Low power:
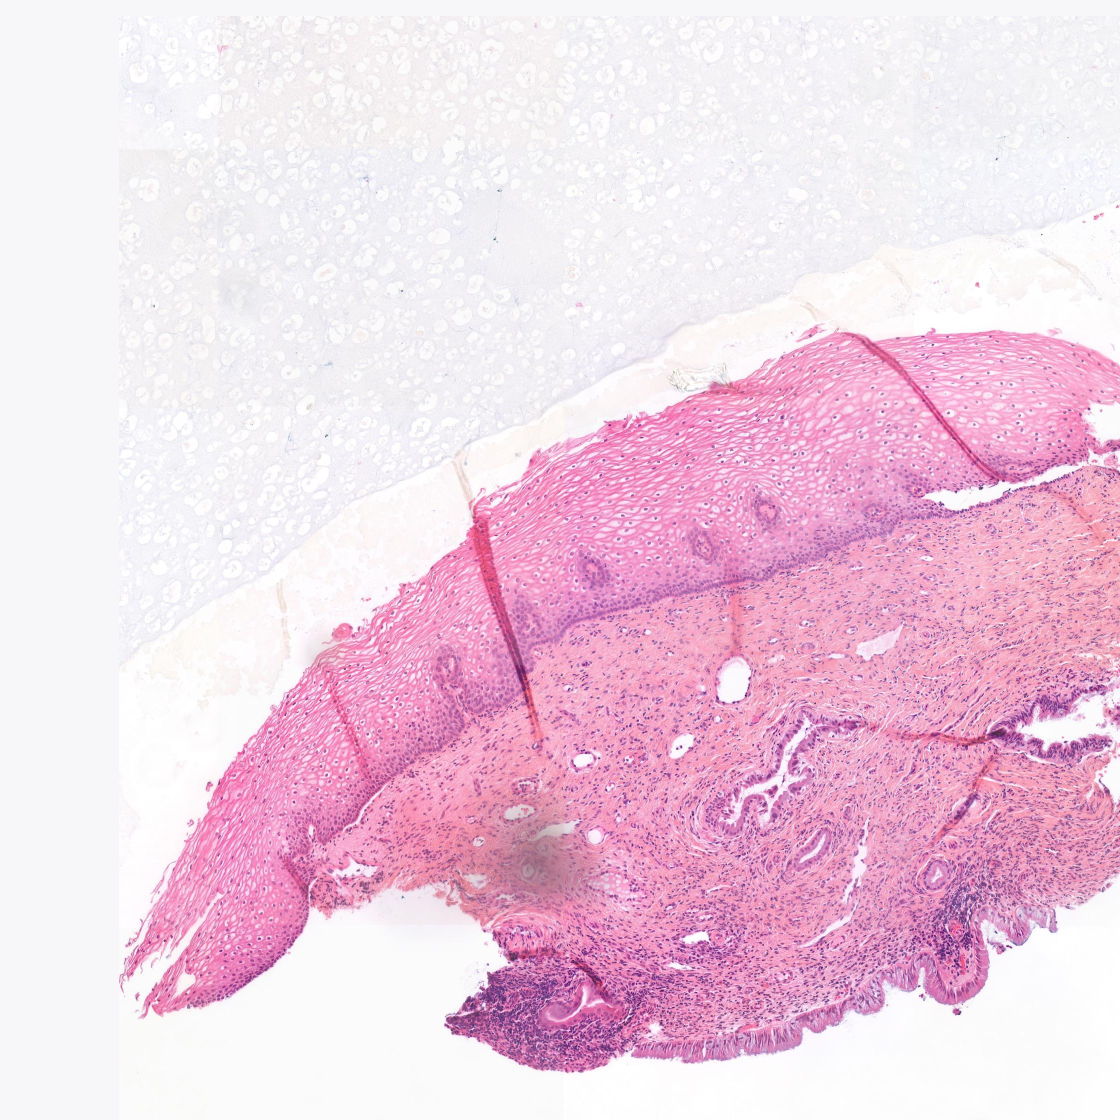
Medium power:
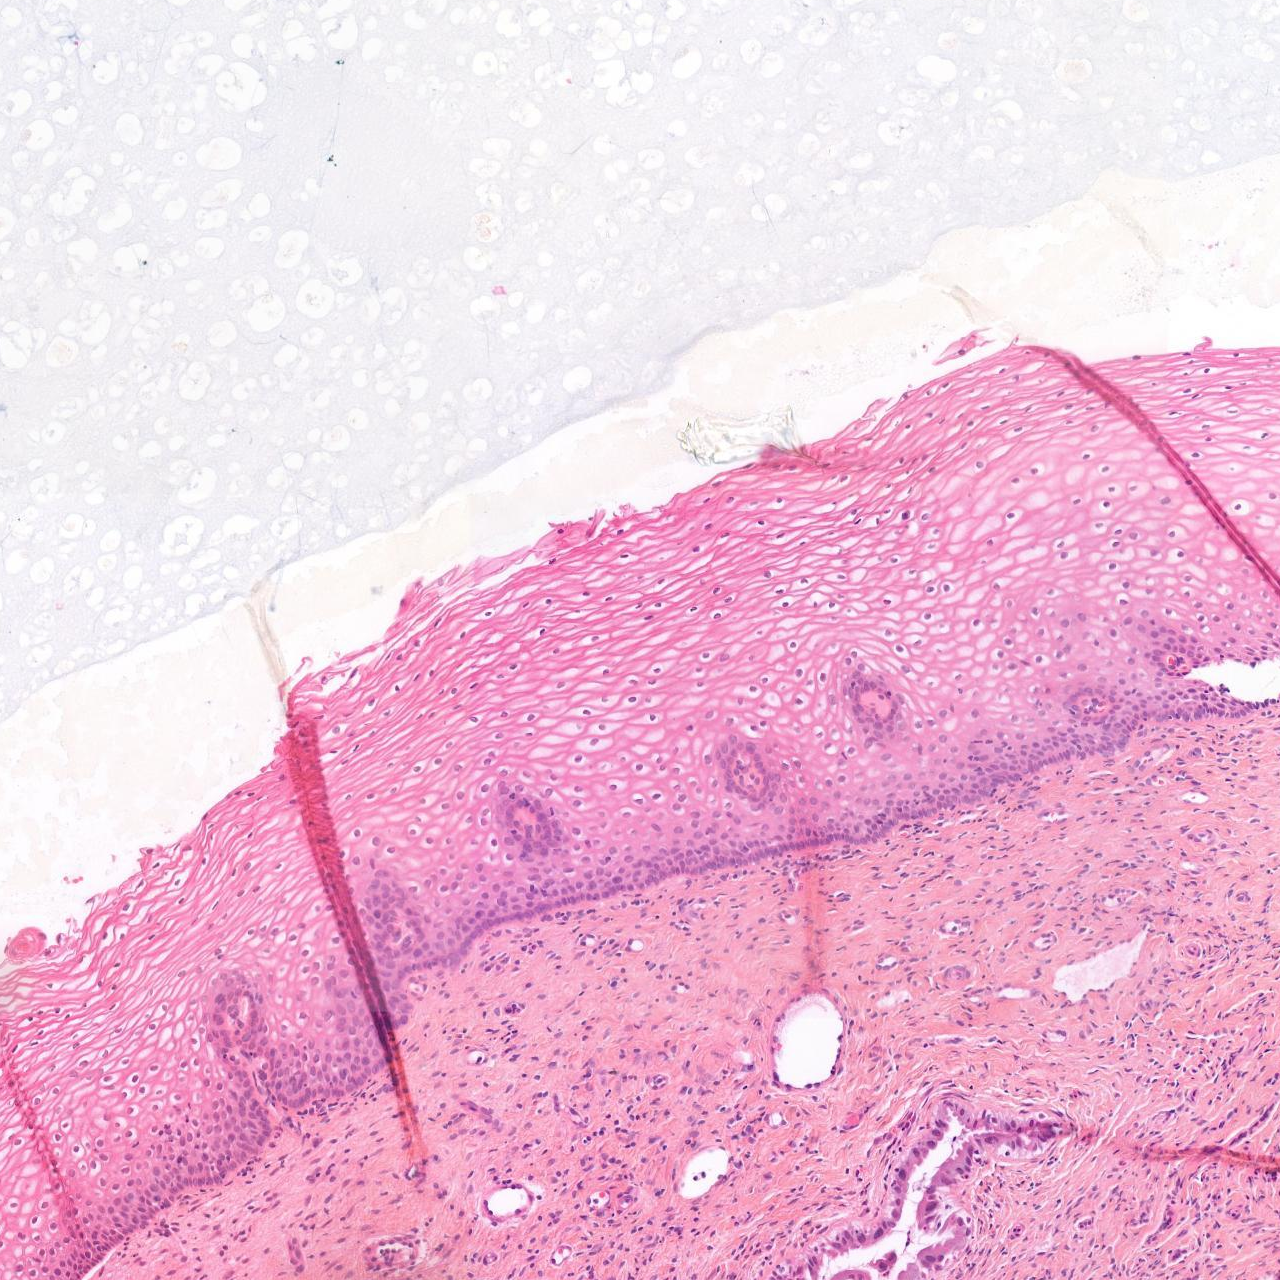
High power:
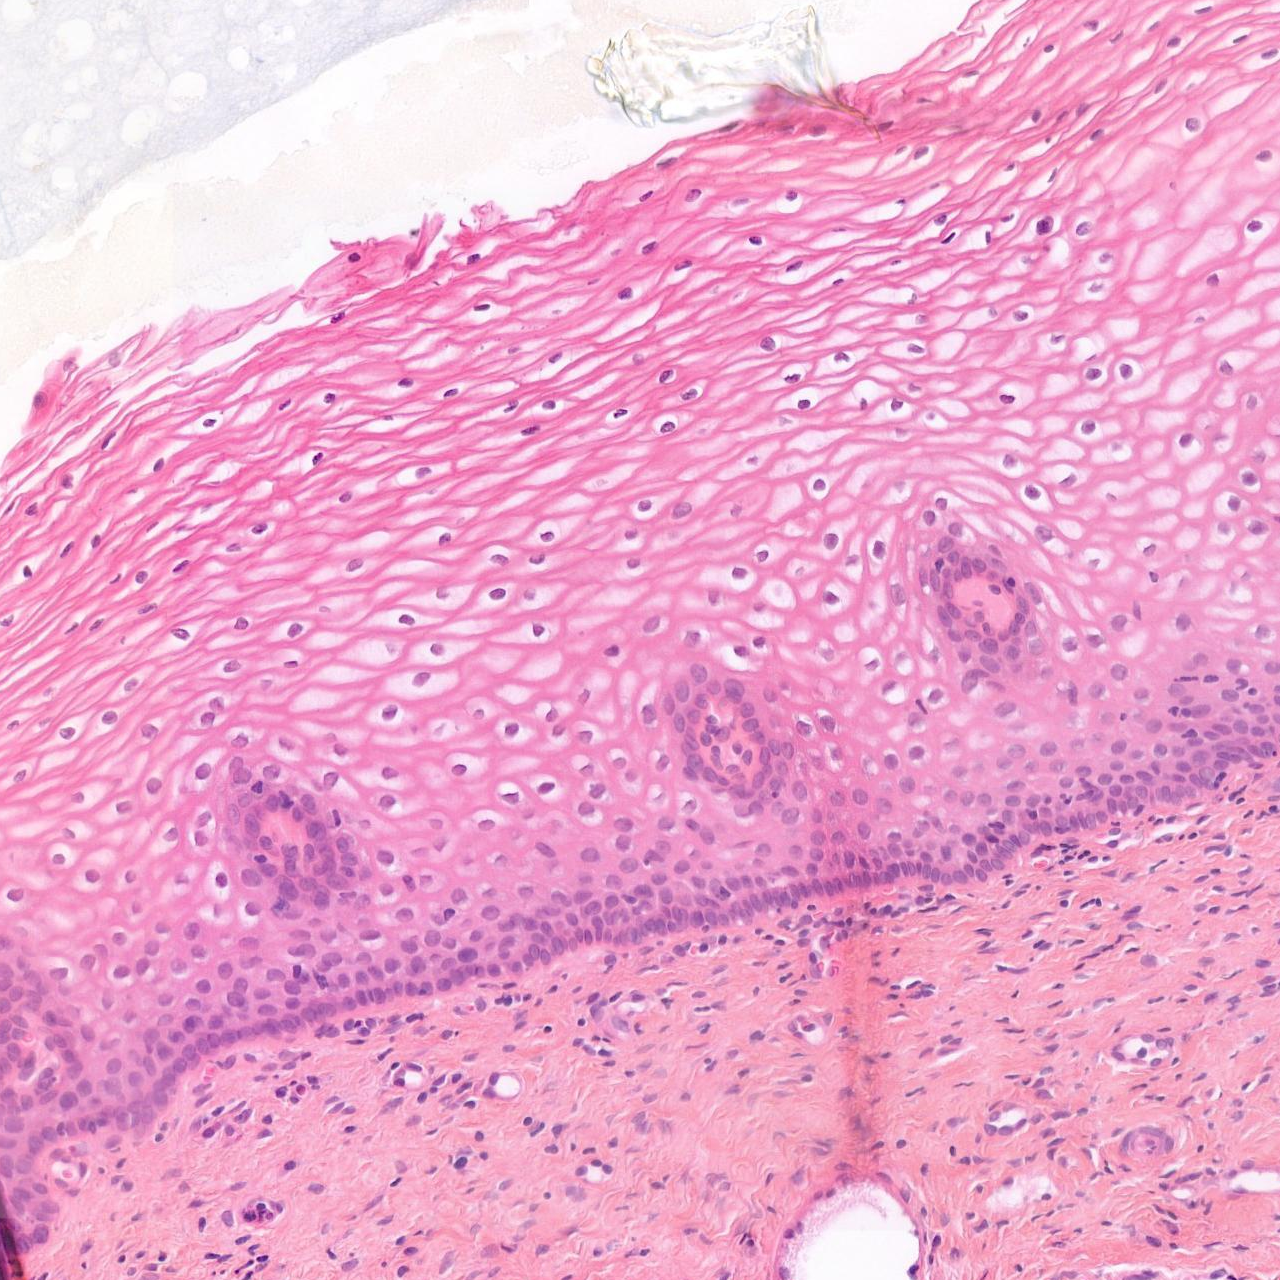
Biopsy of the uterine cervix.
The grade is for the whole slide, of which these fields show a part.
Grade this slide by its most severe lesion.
Most severe finding on the slide: benign.